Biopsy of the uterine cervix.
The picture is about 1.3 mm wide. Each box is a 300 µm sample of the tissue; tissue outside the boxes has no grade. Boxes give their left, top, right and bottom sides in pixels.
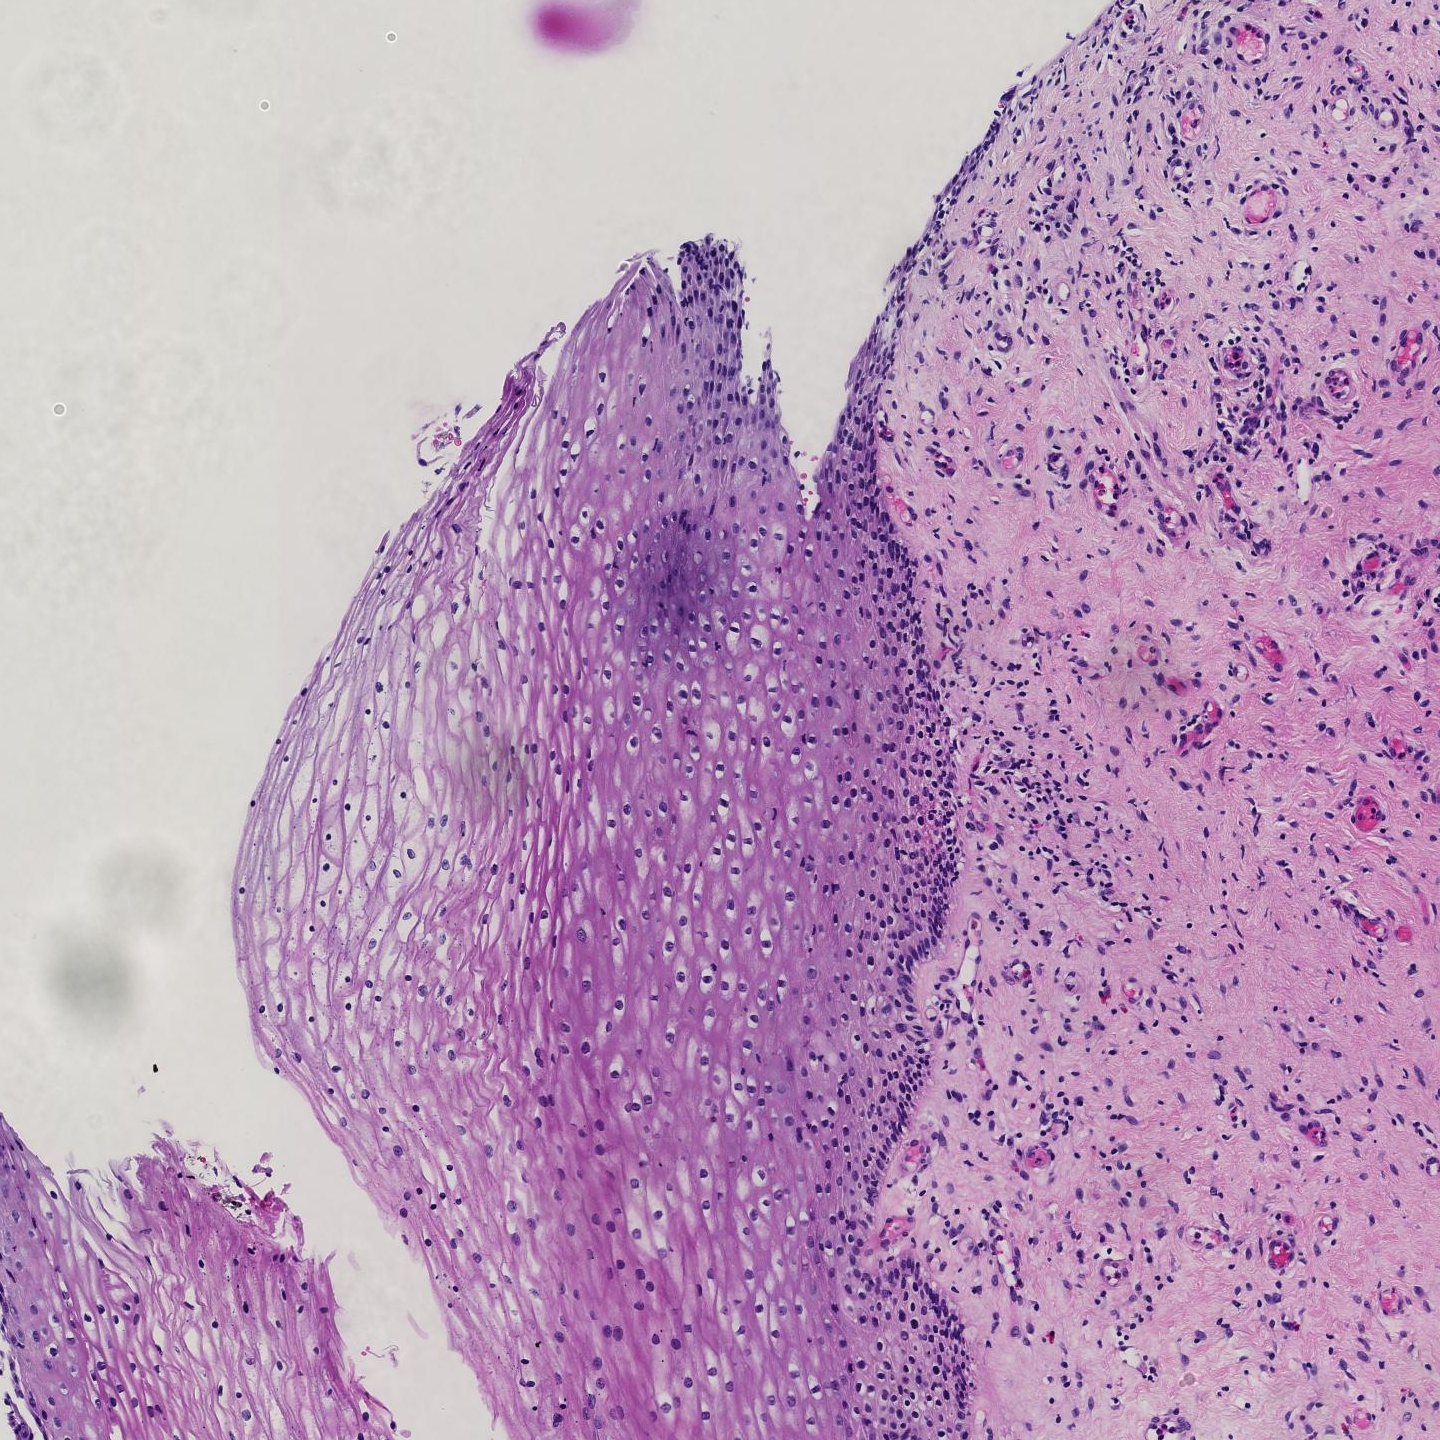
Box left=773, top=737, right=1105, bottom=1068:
Benign (normal or subnormal).